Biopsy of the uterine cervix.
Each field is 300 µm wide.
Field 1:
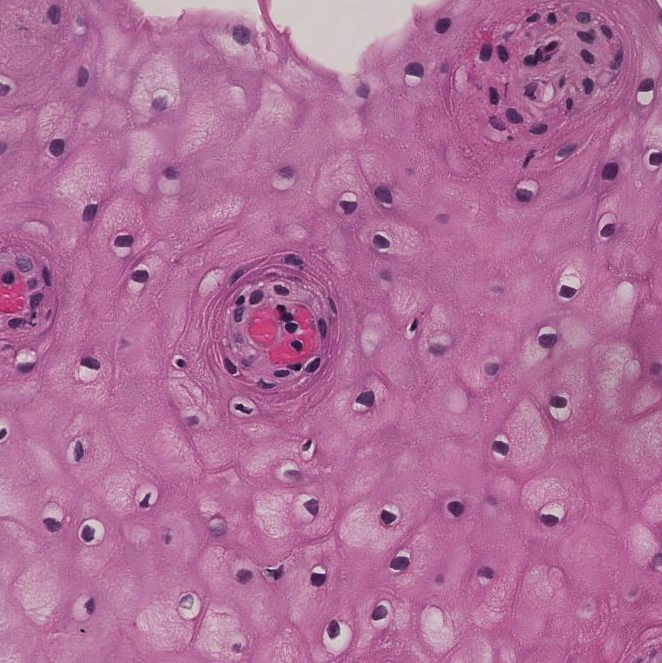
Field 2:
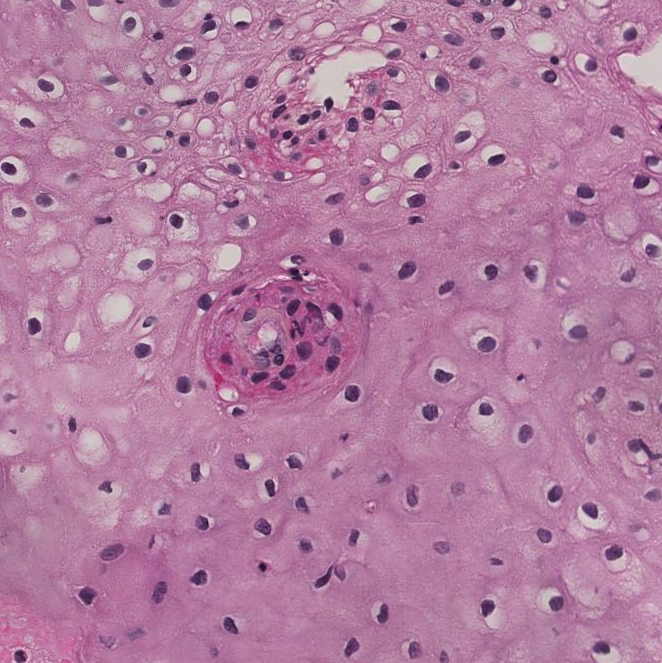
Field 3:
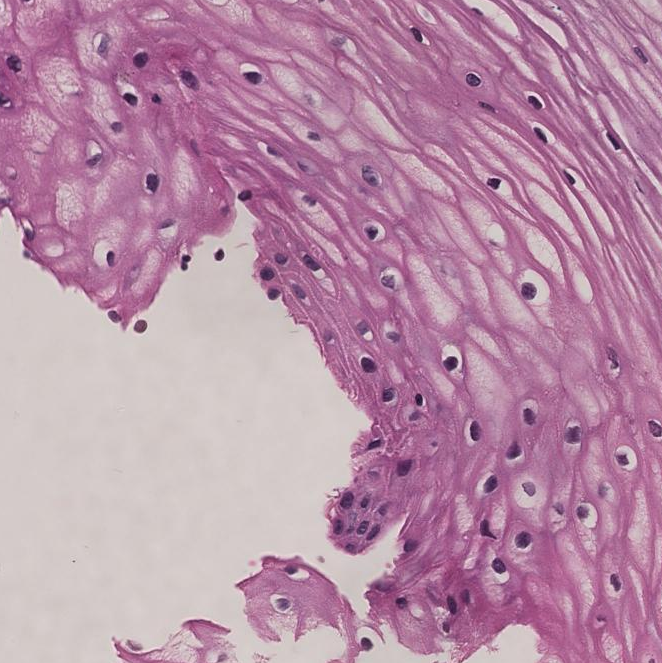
Field 1: benign (normal or subnormal).
Field 2: benign (normal or subnormal).
Field 3: benign (normal or subnormal).